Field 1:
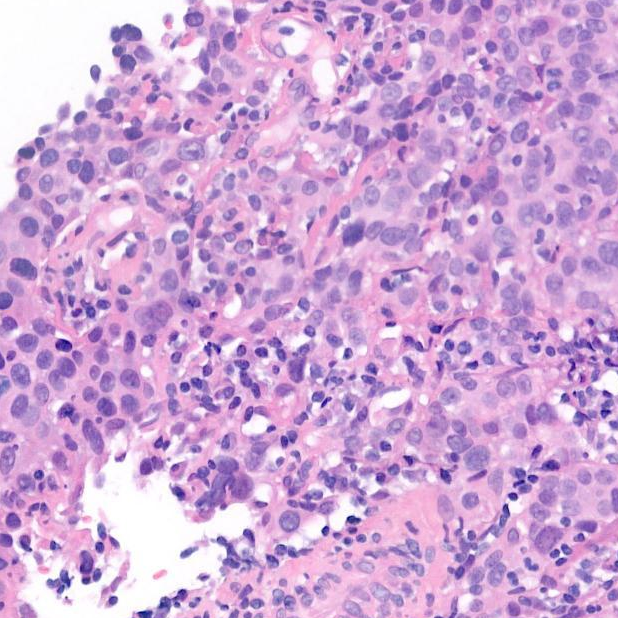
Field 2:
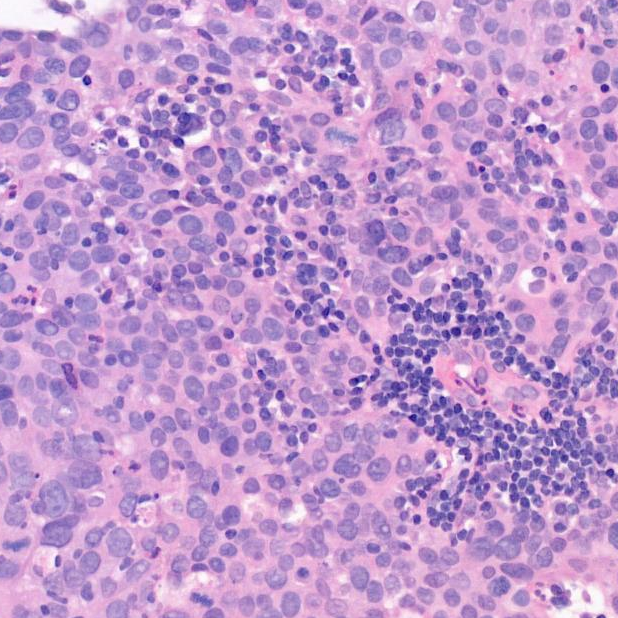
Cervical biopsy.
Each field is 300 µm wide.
Field 1: invasive squamous carcinoma.
Field 2: invasive squamous carcinoma.